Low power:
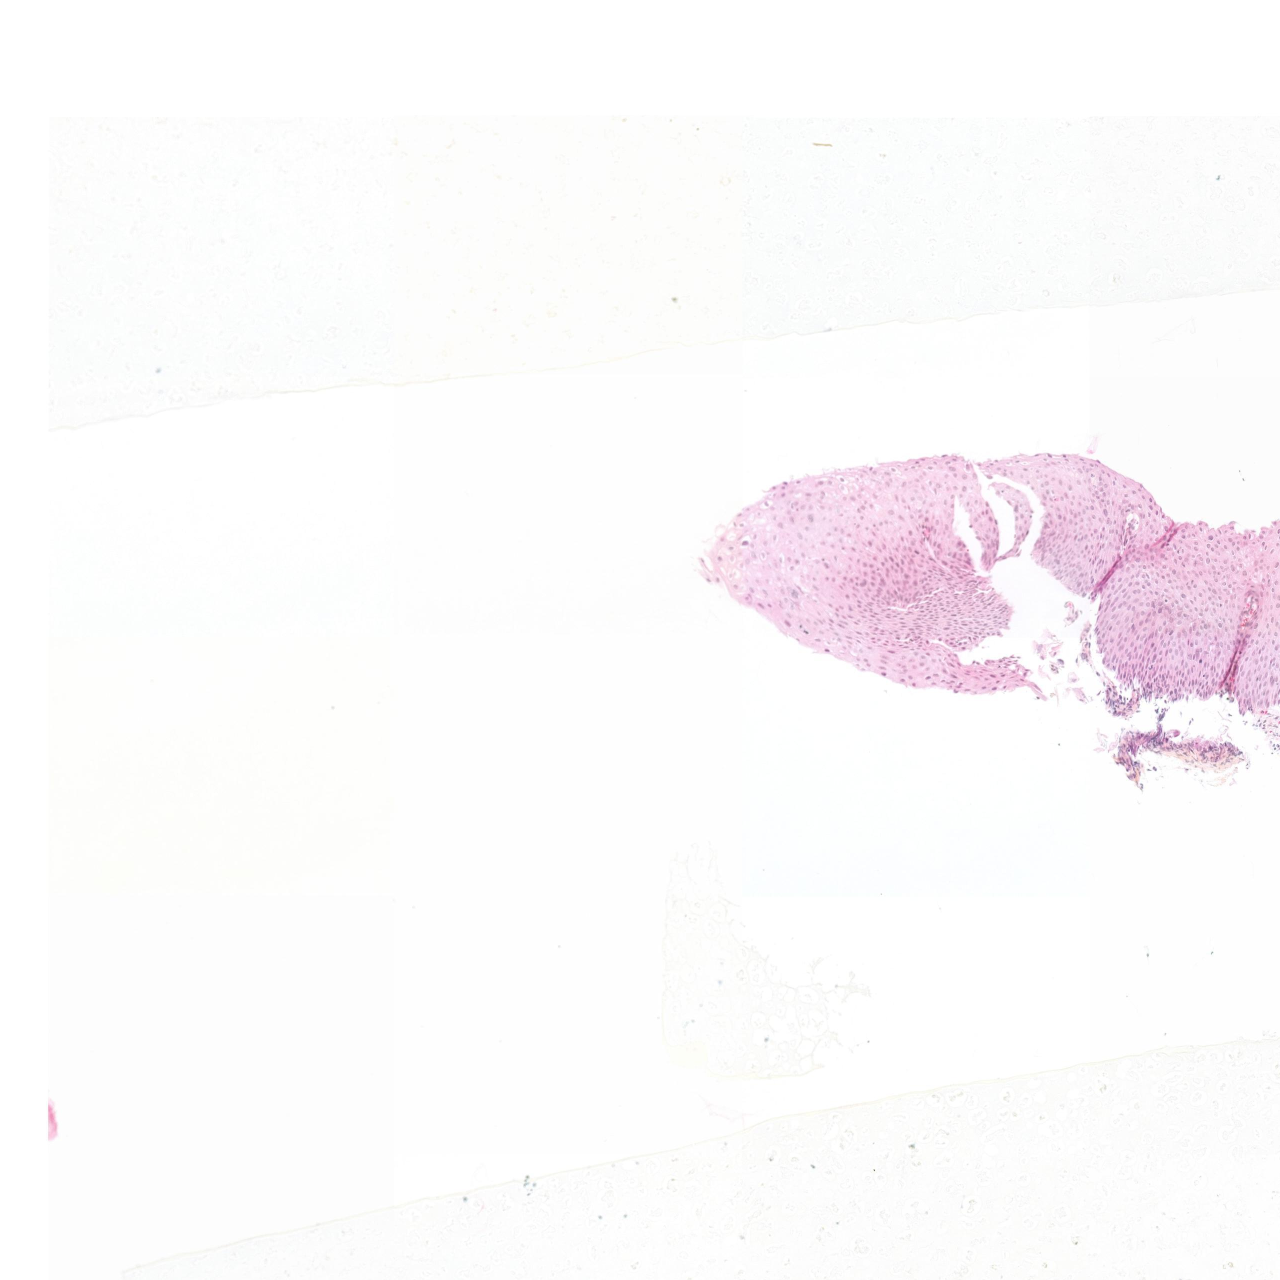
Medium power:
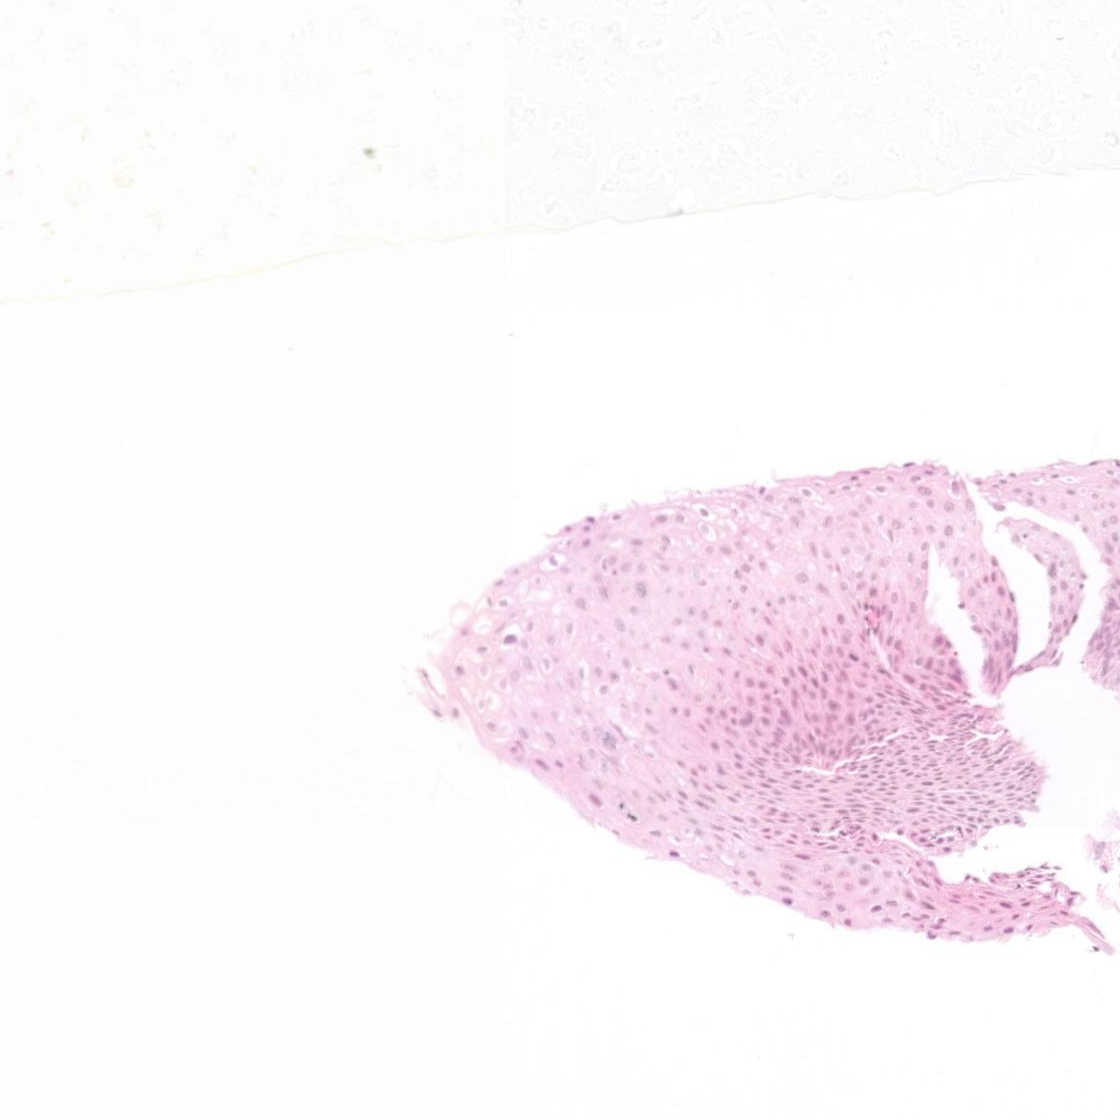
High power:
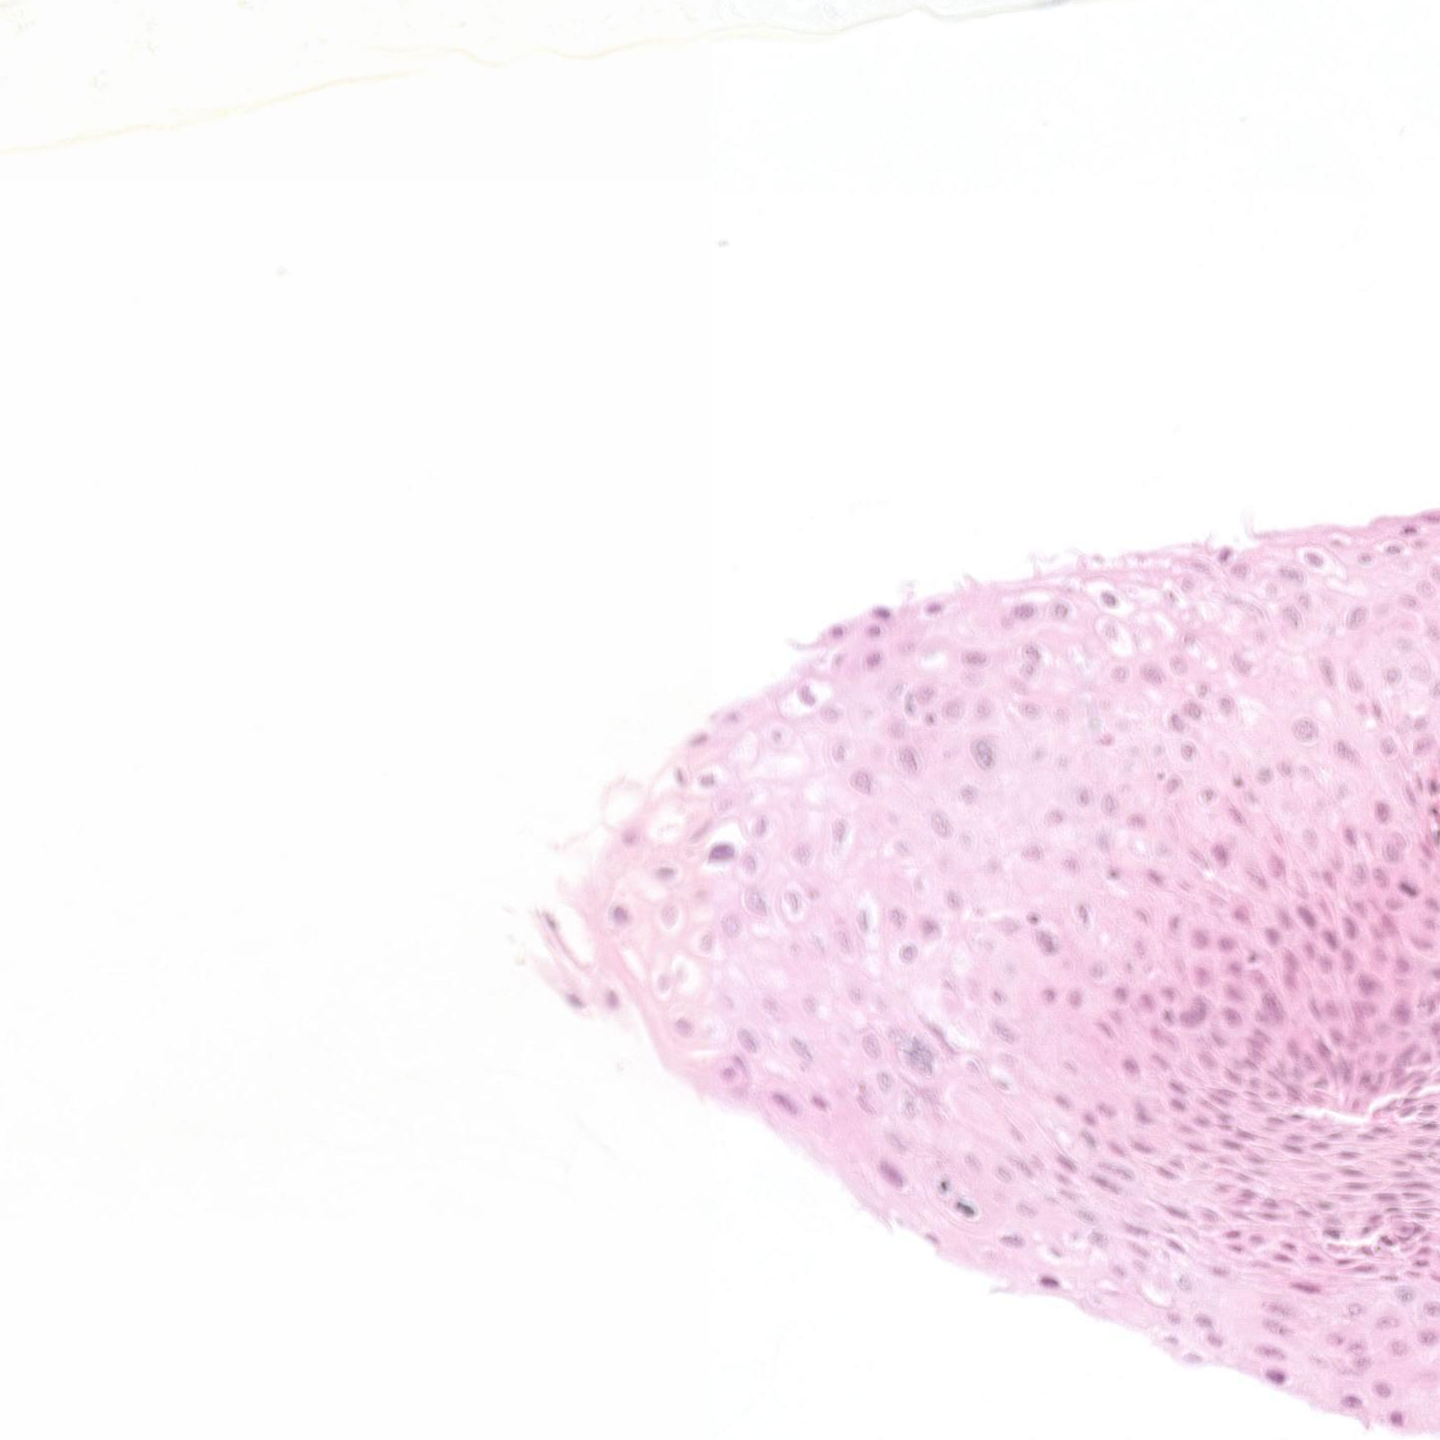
Cervical biopsy.
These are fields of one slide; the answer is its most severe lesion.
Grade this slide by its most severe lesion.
LSIL (low-grade squamous intraepithelial lesion).